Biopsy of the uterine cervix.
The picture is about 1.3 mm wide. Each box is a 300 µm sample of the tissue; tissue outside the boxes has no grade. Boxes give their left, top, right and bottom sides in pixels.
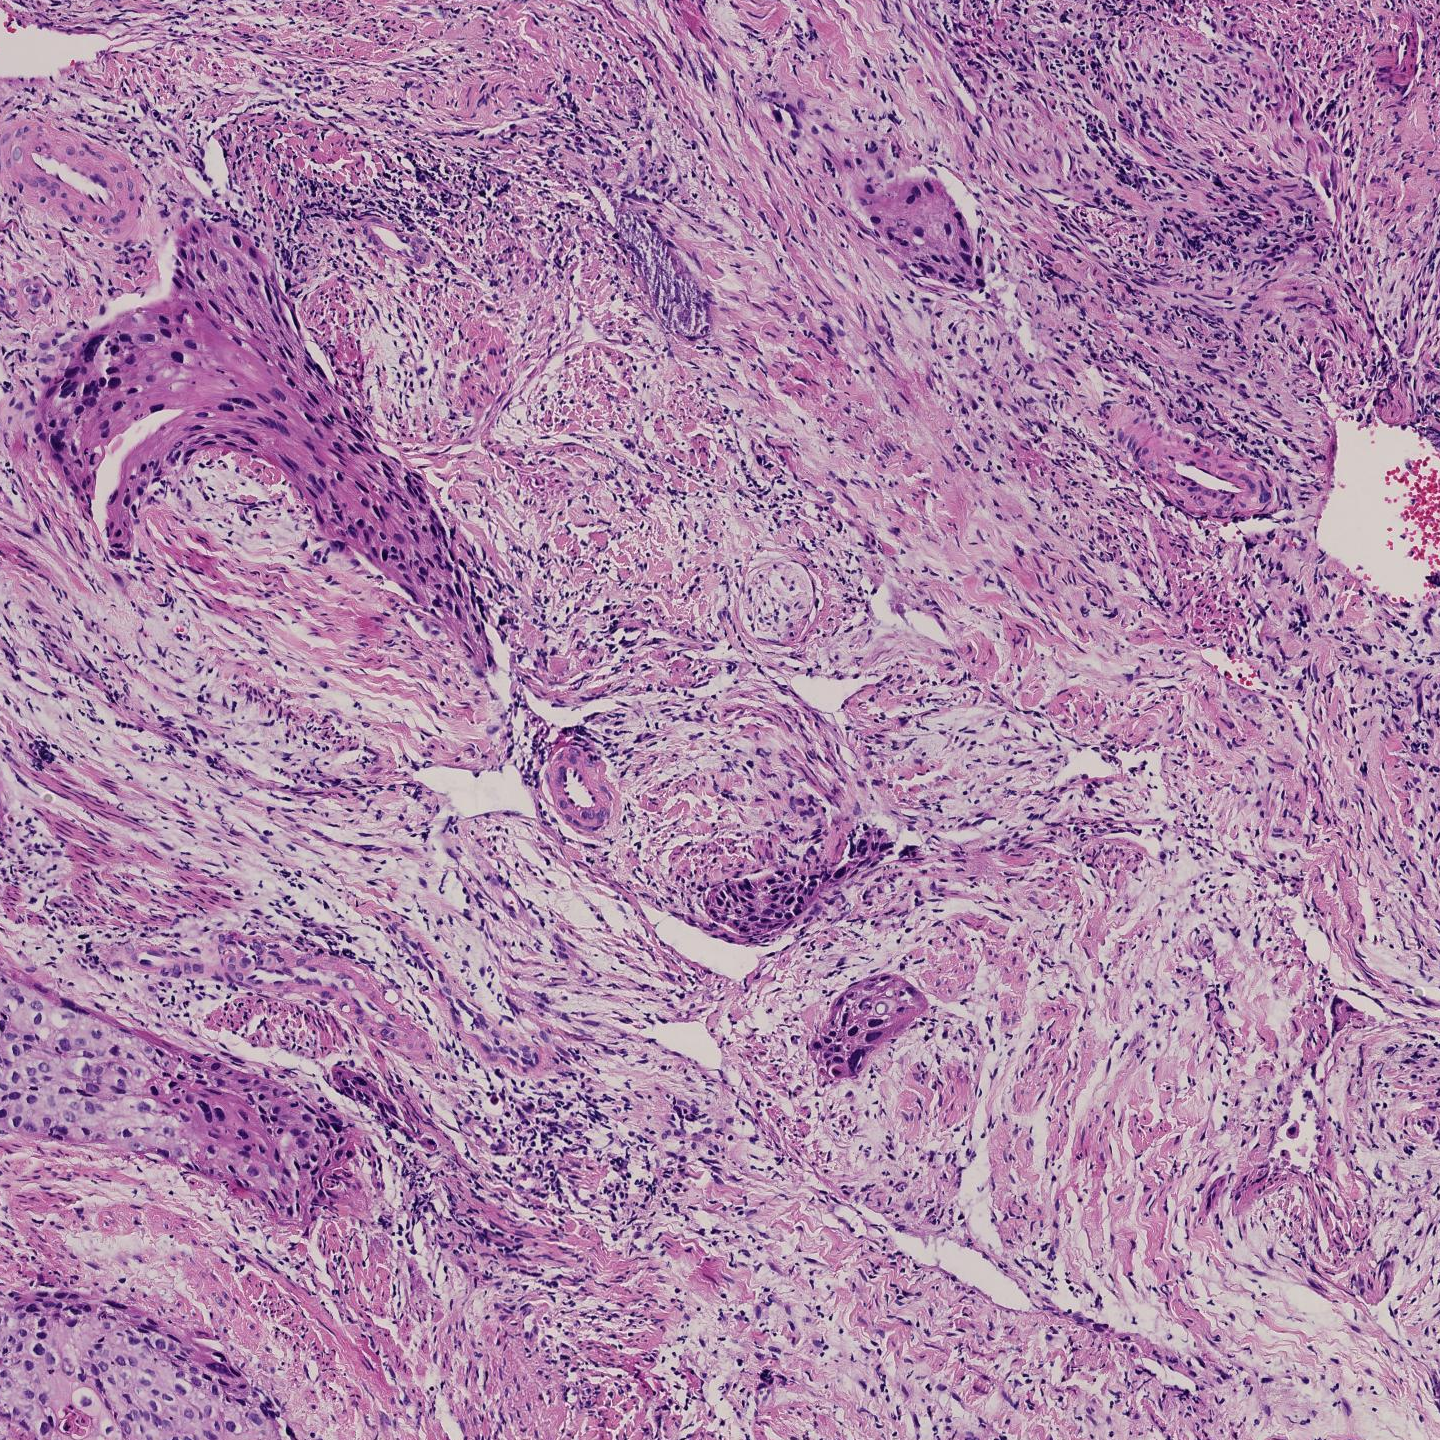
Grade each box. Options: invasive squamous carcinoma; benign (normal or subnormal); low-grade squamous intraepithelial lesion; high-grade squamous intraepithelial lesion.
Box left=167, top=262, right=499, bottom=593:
Invasive squamous carcinoma.
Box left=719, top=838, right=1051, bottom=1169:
Invasive squamous carcinoma.